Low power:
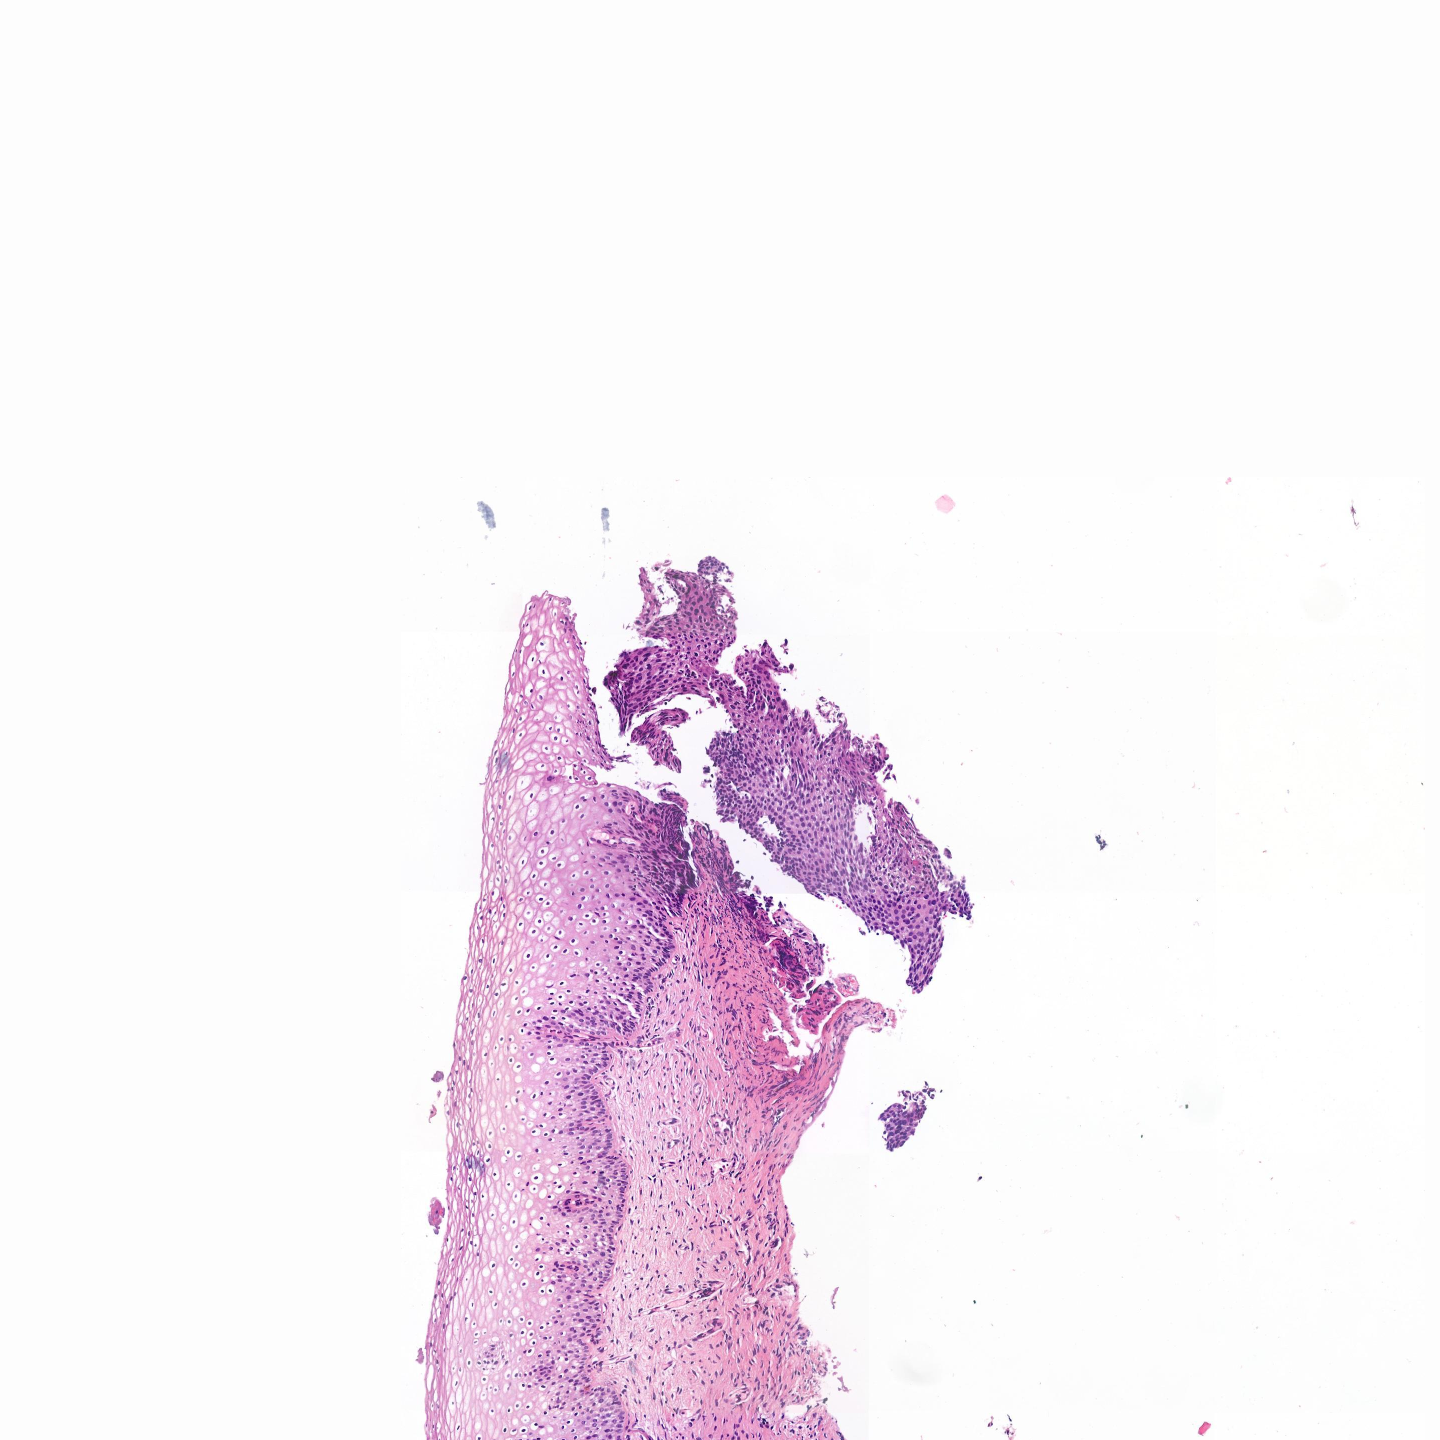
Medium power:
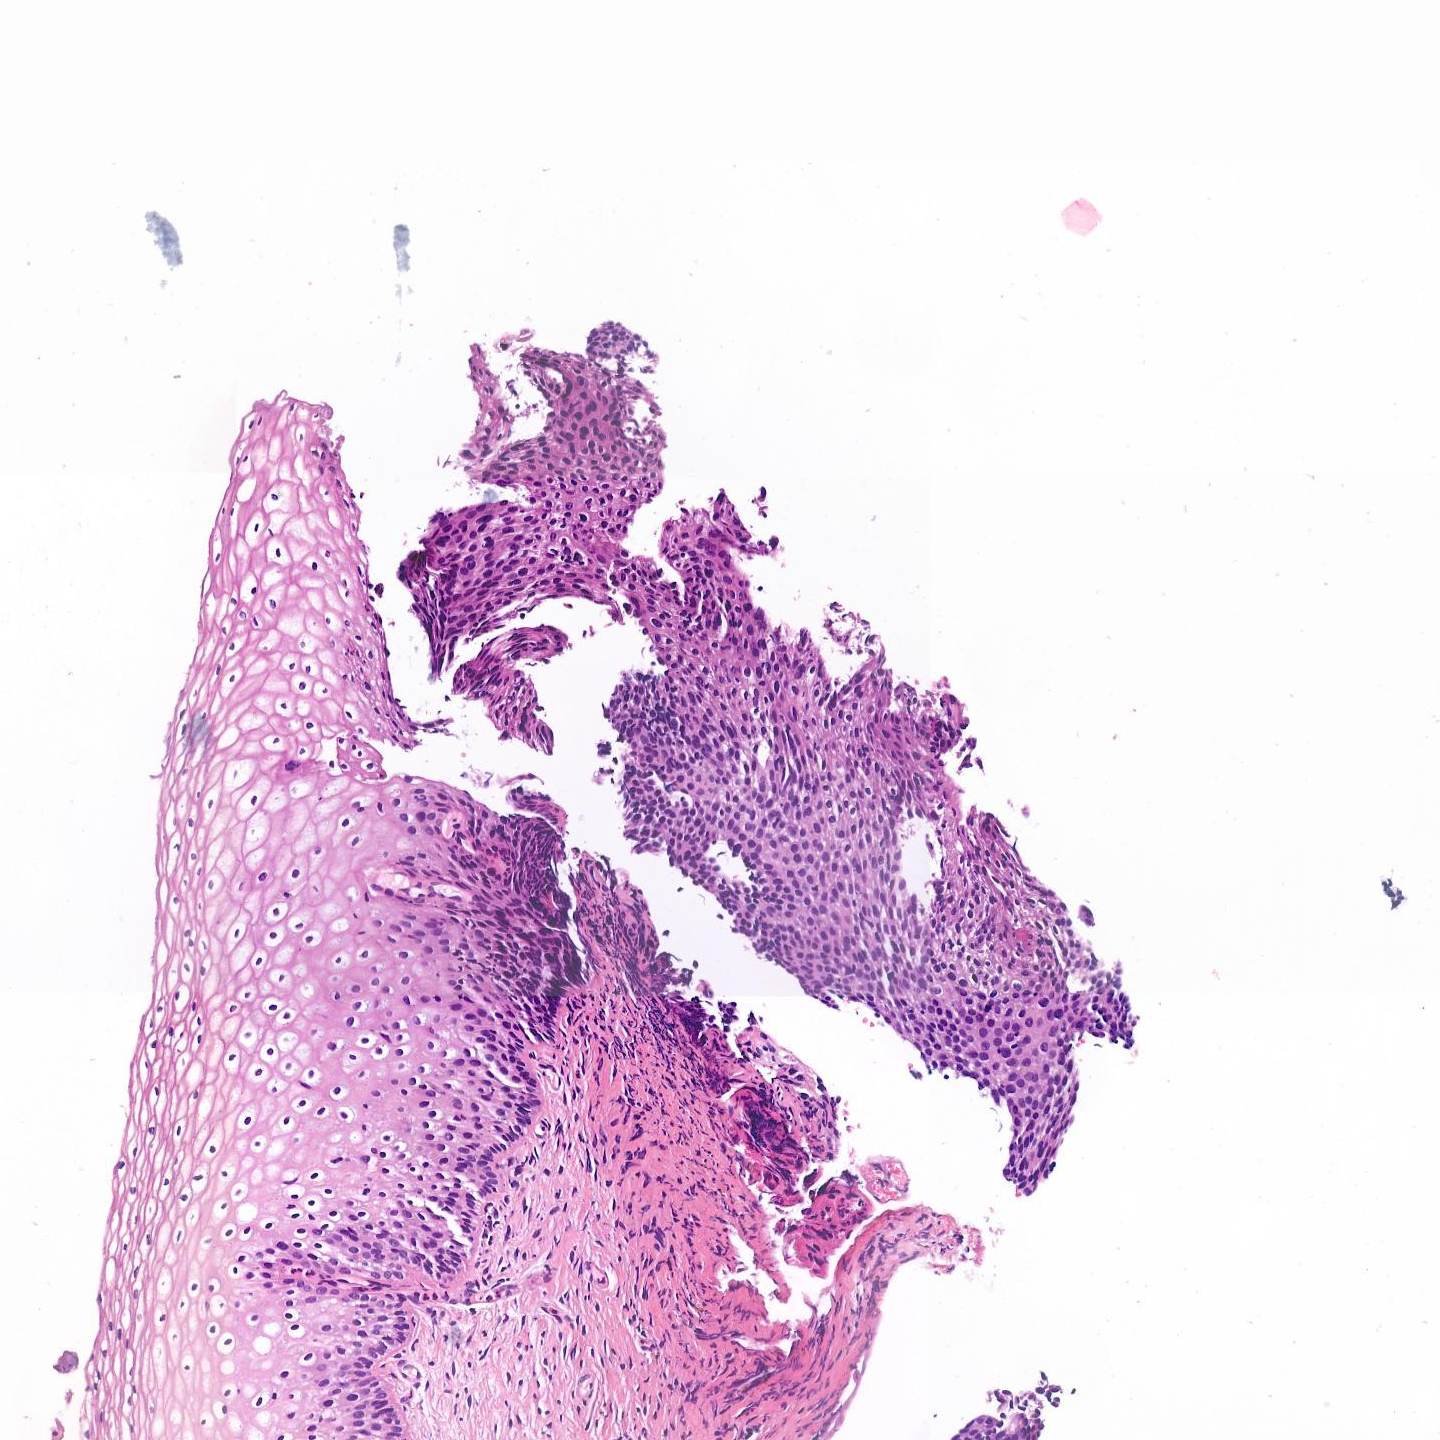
Cervical biopsy.
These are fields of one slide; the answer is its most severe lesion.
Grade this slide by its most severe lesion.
Slide grade: high-grade squamous intraepithelial lesion.